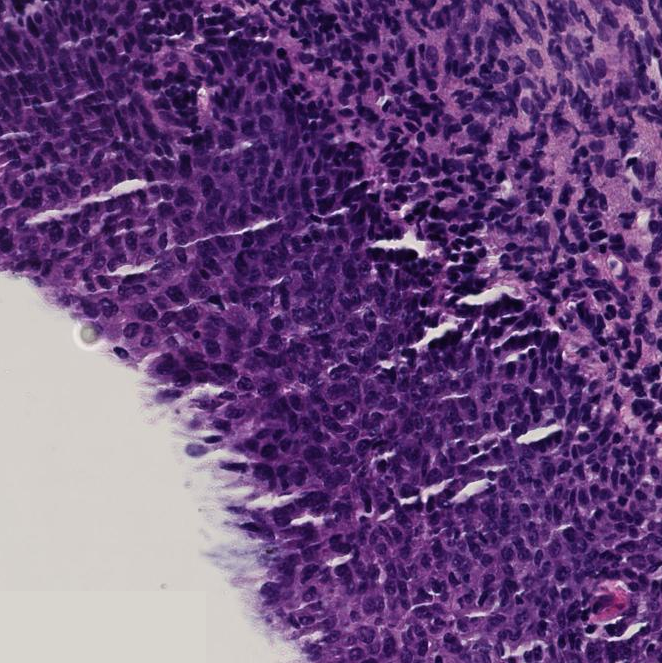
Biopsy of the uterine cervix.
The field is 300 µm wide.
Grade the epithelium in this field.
High-grade squamous intraepithelial lesion.